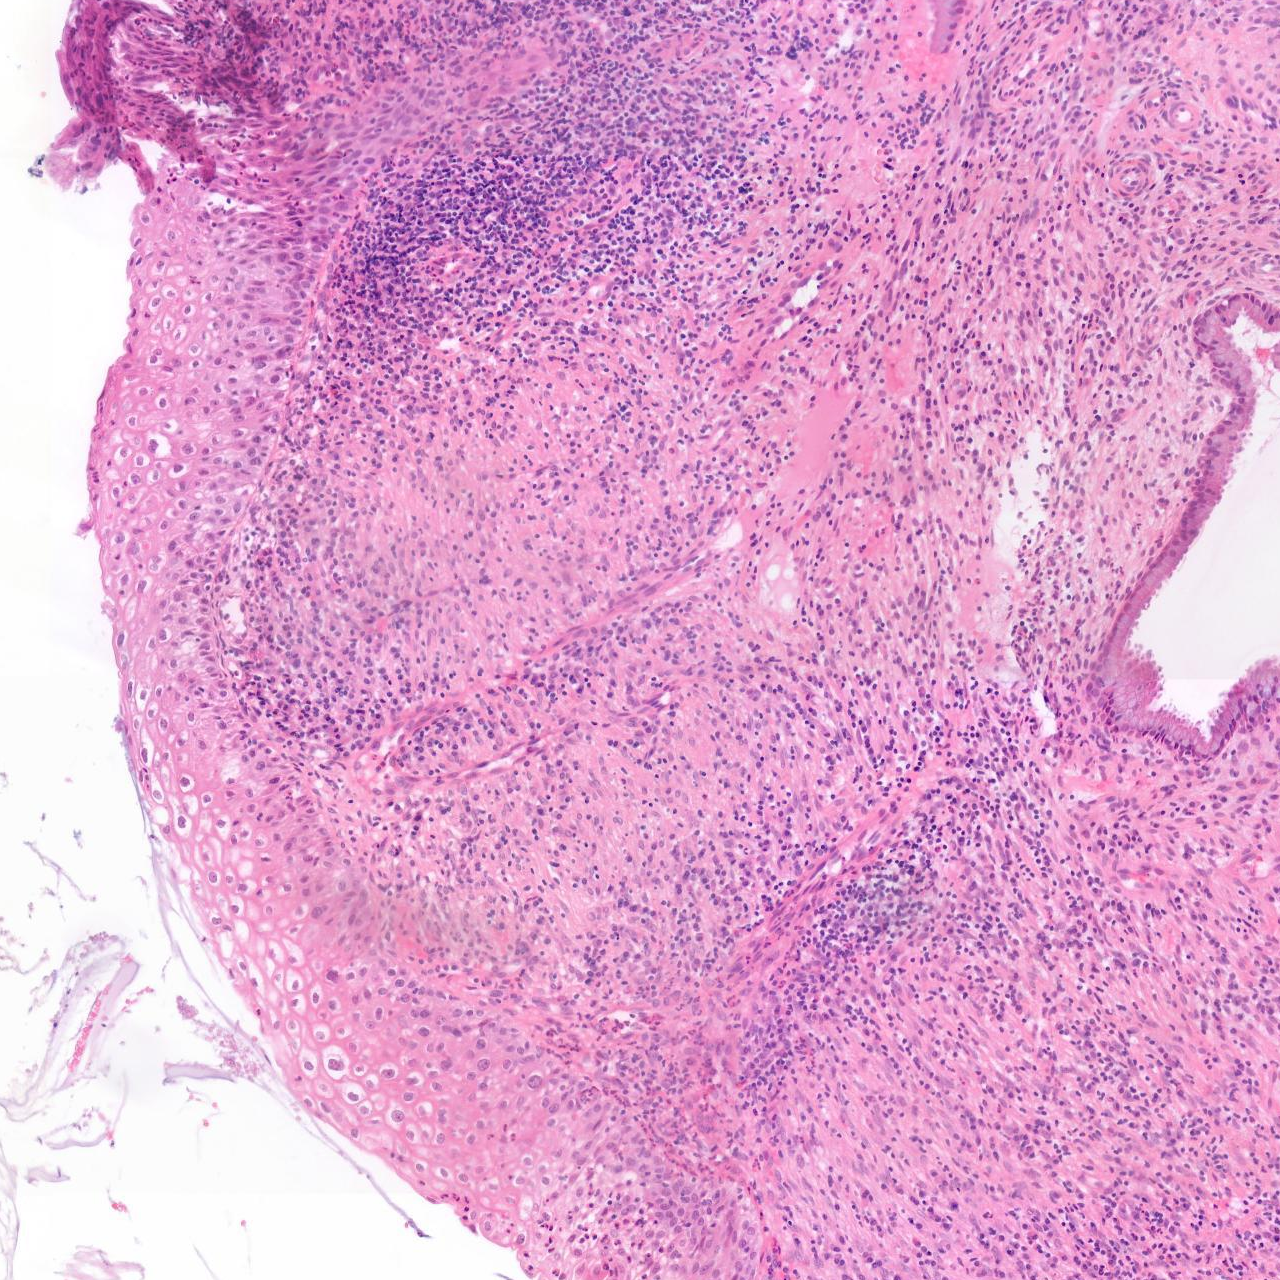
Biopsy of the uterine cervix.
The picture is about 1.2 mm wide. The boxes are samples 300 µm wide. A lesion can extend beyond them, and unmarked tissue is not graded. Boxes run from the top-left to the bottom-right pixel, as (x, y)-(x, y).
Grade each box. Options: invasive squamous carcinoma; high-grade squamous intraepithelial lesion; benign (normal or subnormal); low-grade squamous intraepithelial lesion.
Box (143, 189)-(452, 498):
Low-grade squamous intraepithelial lesion.
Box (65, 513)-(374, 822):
Low-grade squamous intraepithelial lesion.
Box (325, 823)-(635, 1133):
Low-grade squamous intraepithelial lesion.